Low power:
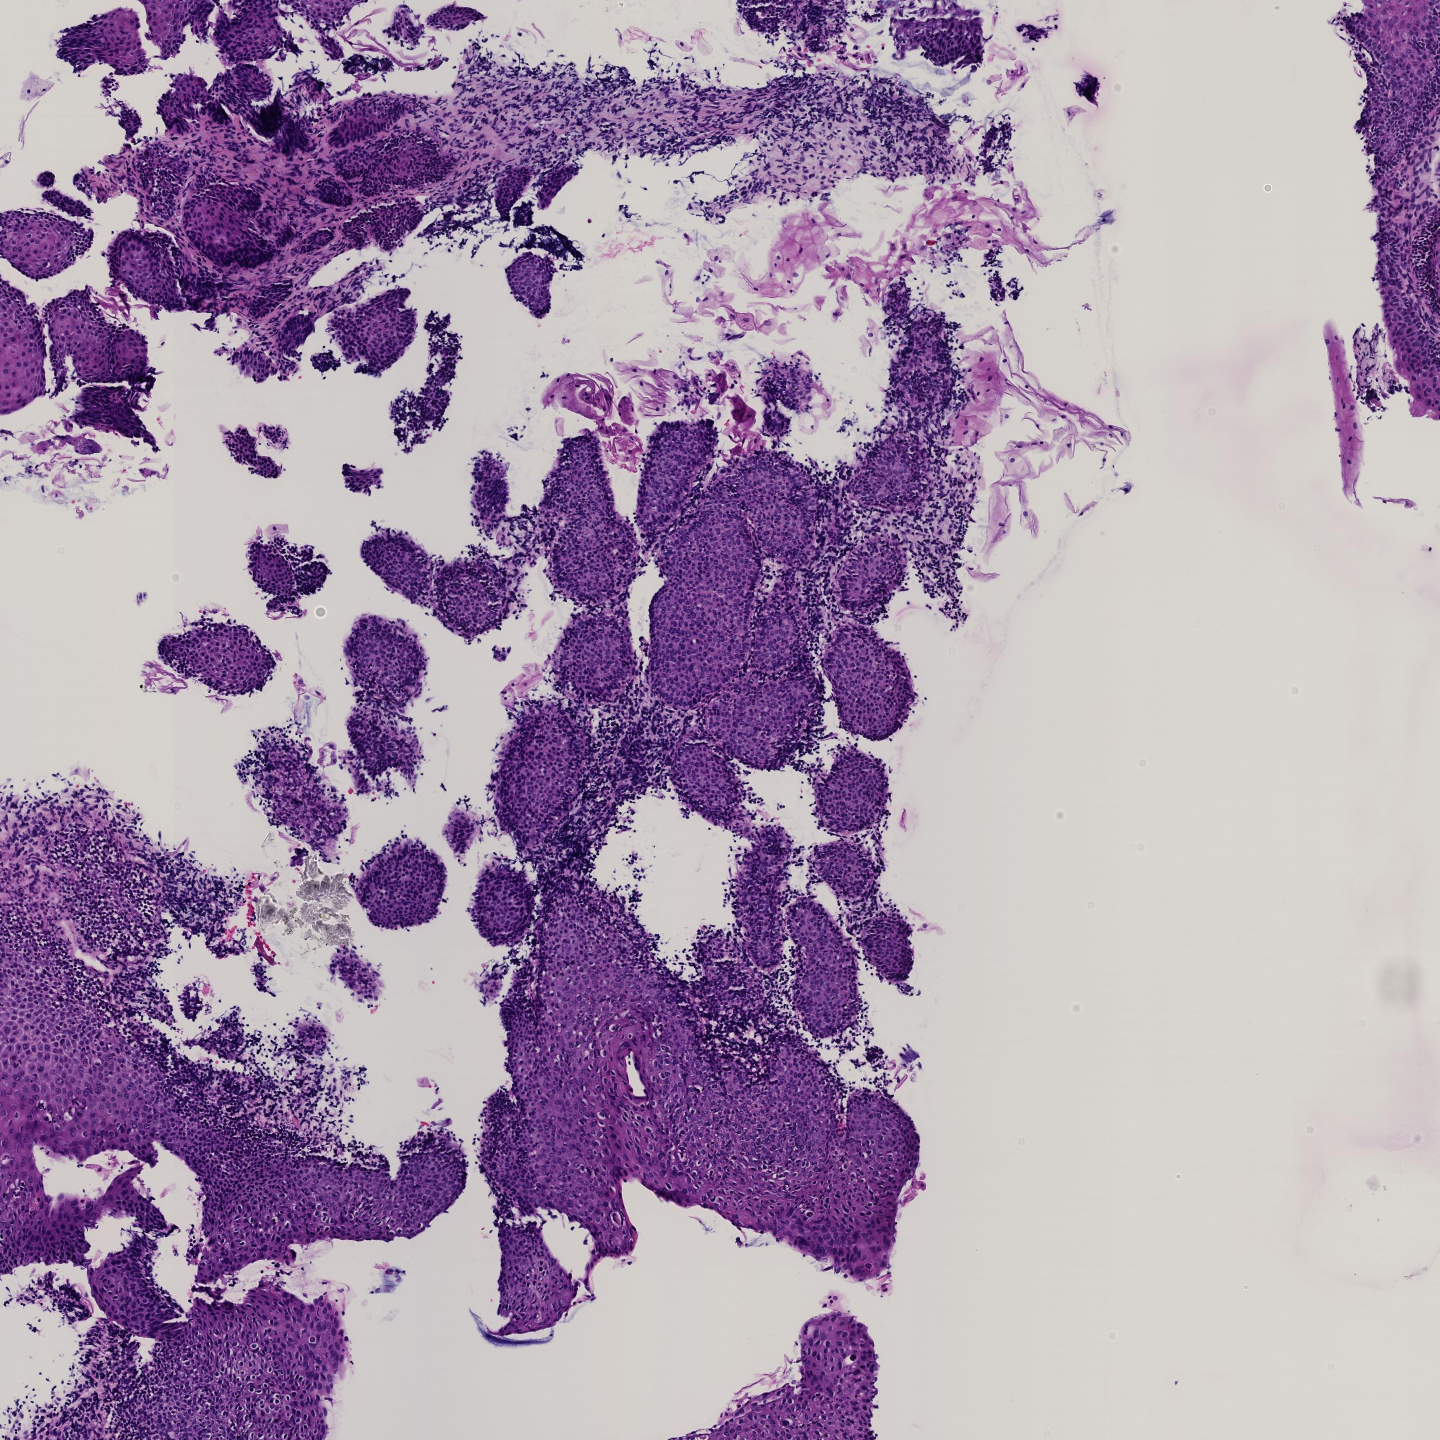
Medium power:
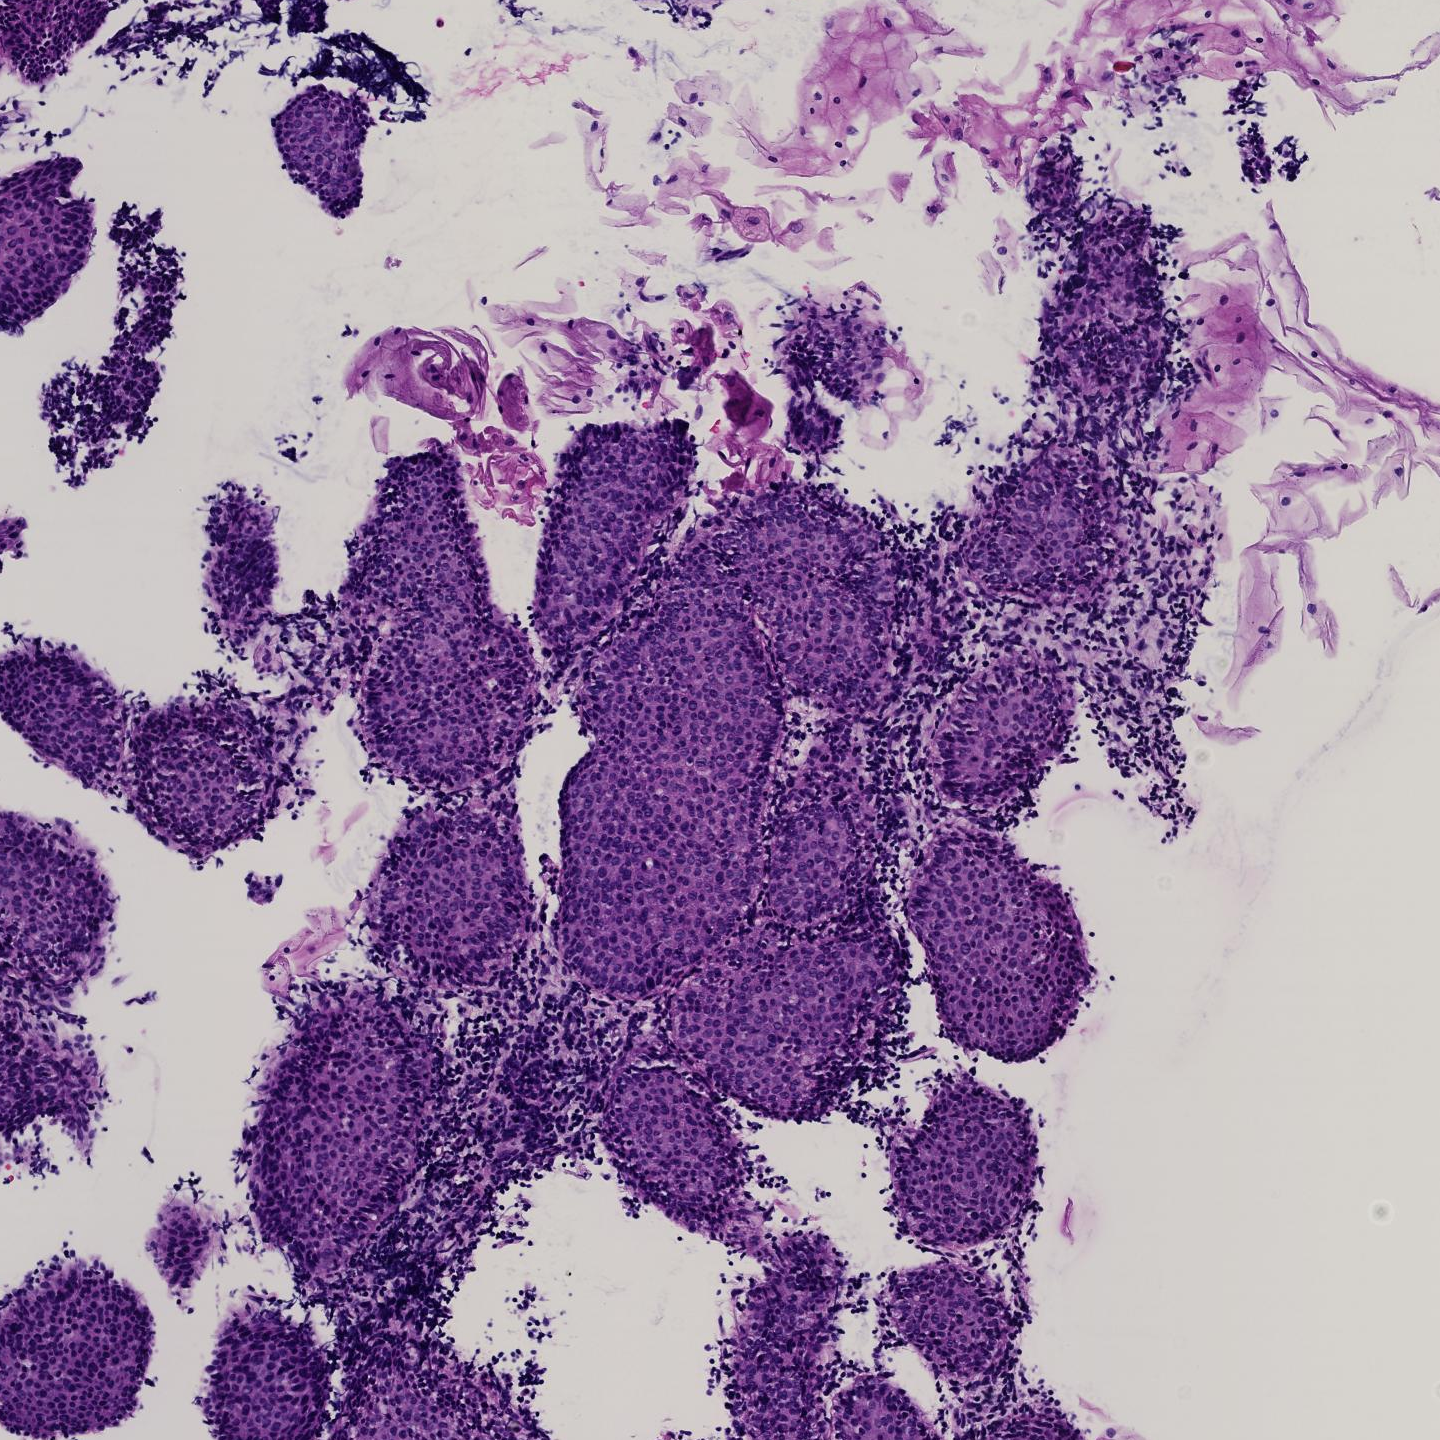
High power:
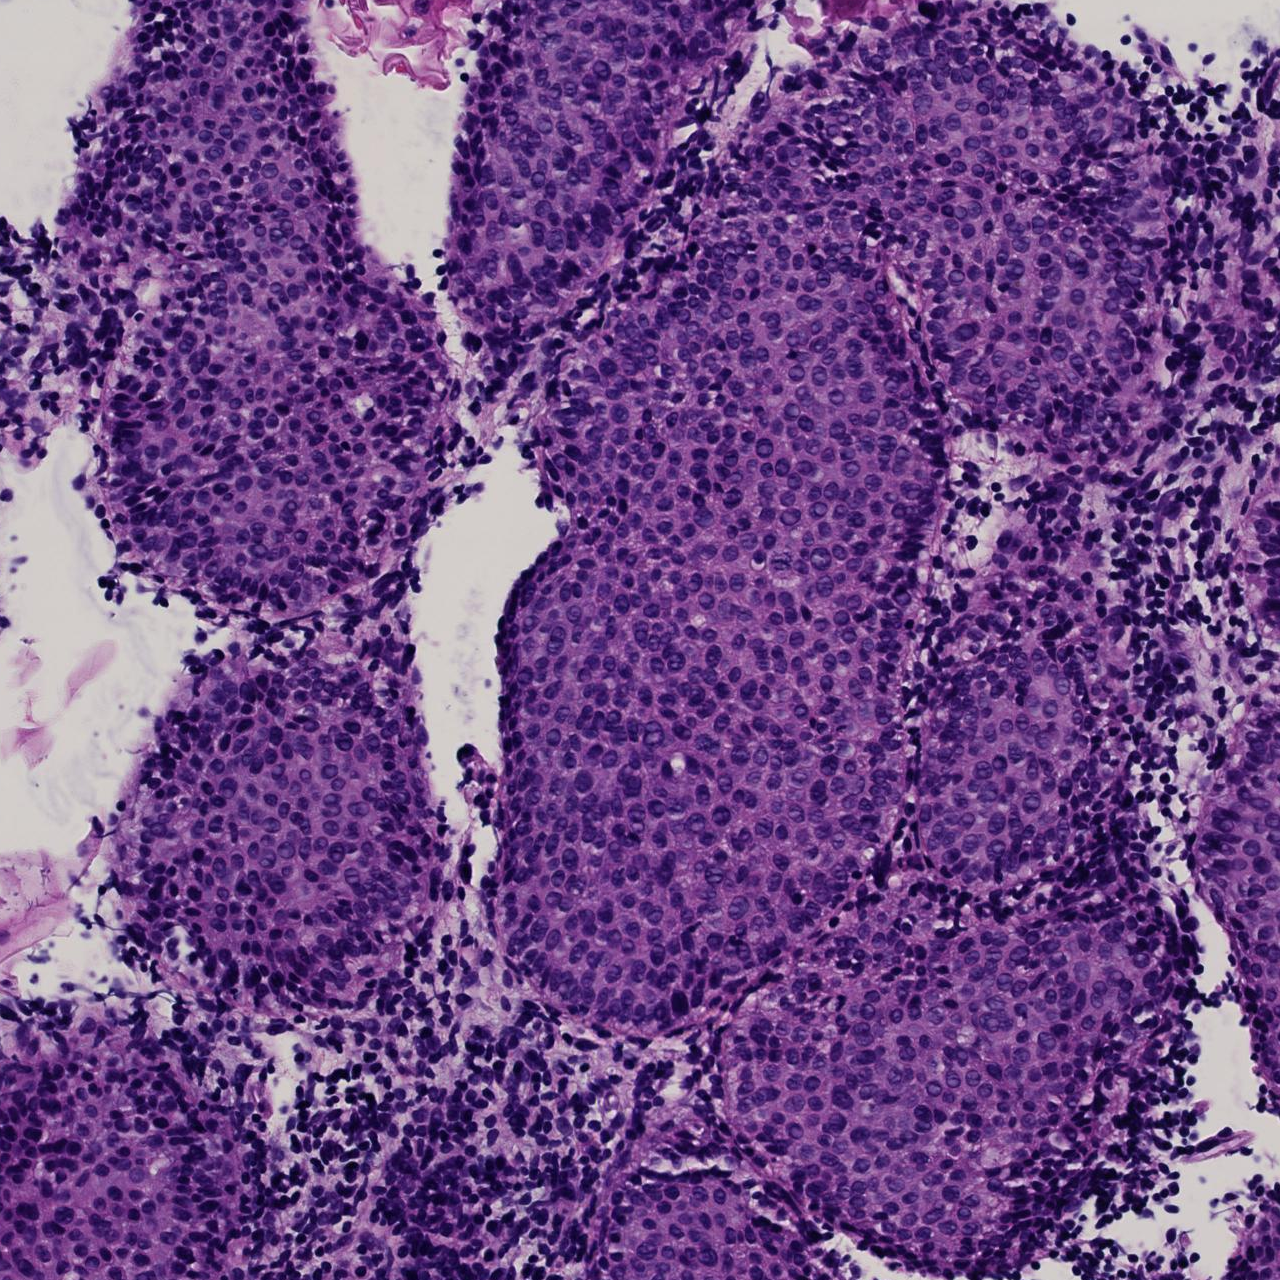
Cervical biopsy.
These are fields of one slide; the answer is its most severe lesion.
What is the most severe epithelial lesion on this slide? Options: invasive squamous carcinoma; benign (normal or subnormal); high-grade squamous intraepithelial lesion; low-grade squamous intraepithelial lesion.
Invasive squamous carcinoma.